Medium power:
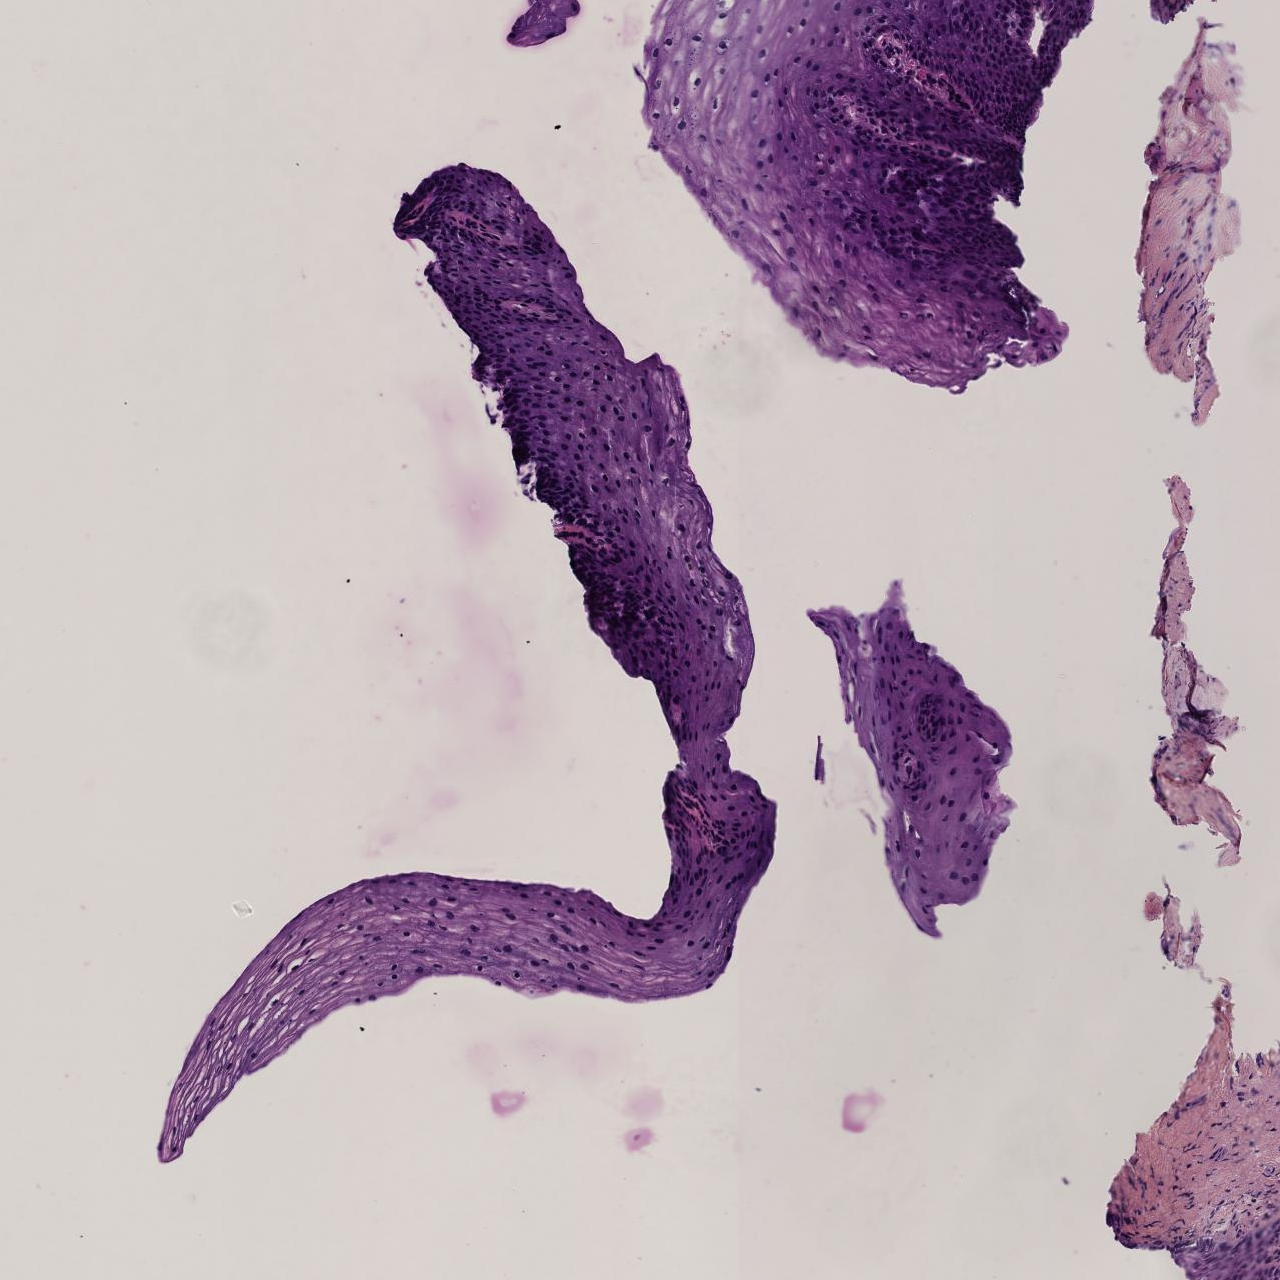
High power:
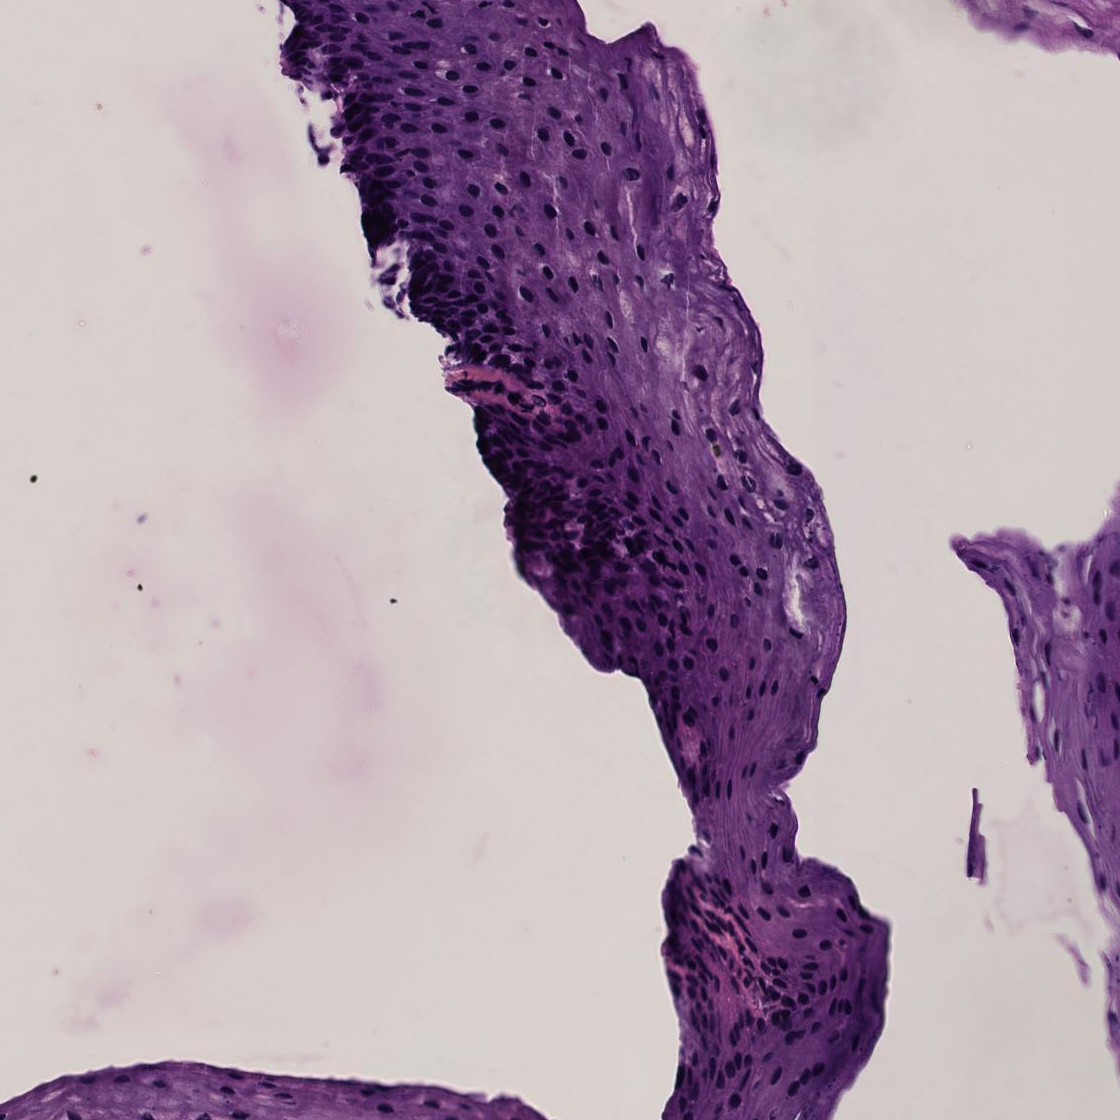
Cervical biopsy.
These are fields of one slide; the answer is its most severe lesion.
Slide grade: benign.